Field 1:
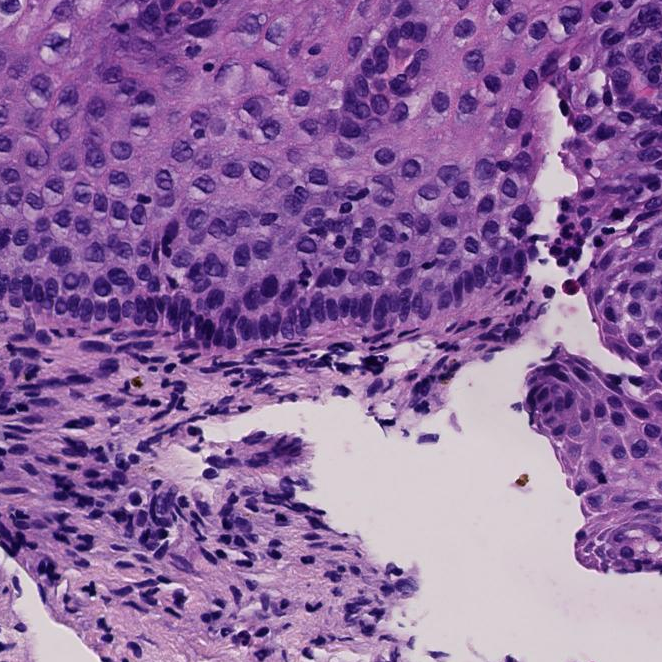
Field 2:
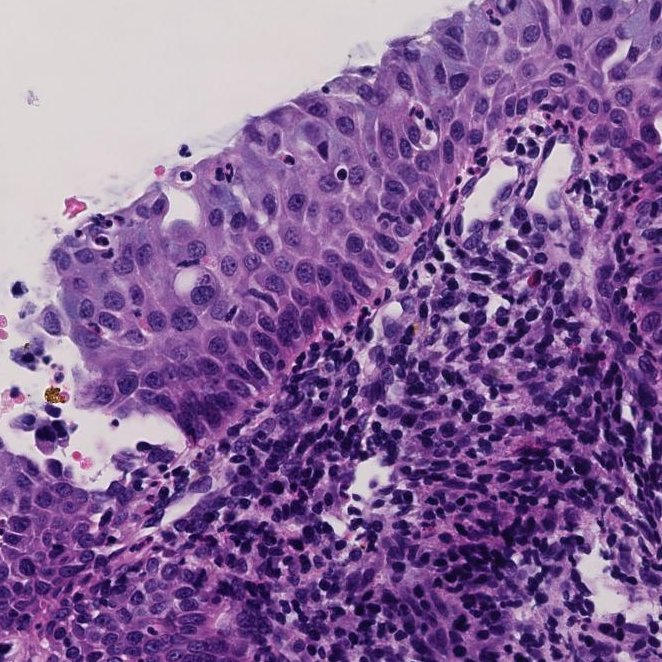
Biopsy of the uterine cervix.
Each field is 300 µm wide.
Field 1: benign (normal or subnormal).
Field 2: benign (normal or subnormal).